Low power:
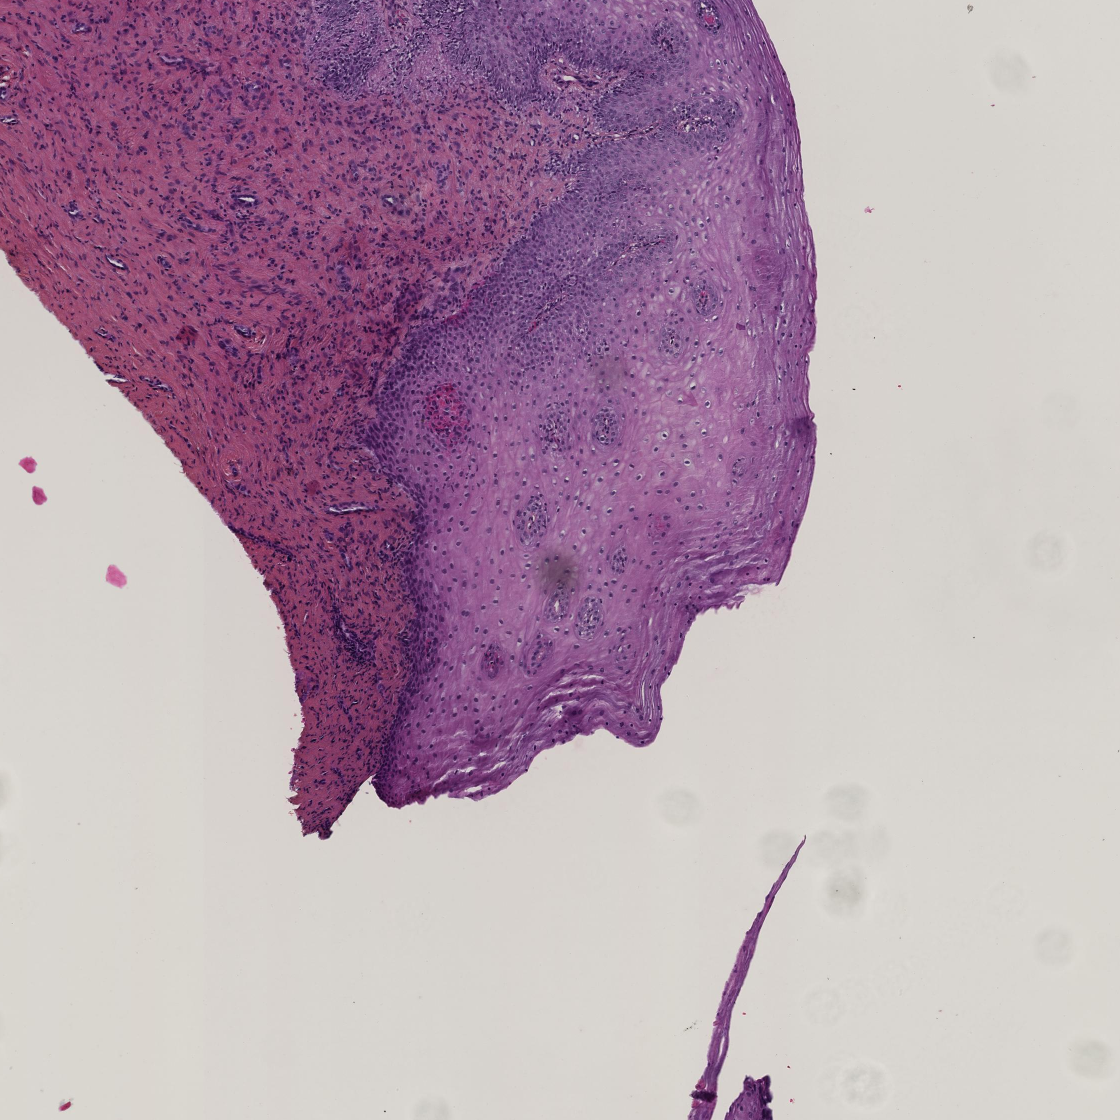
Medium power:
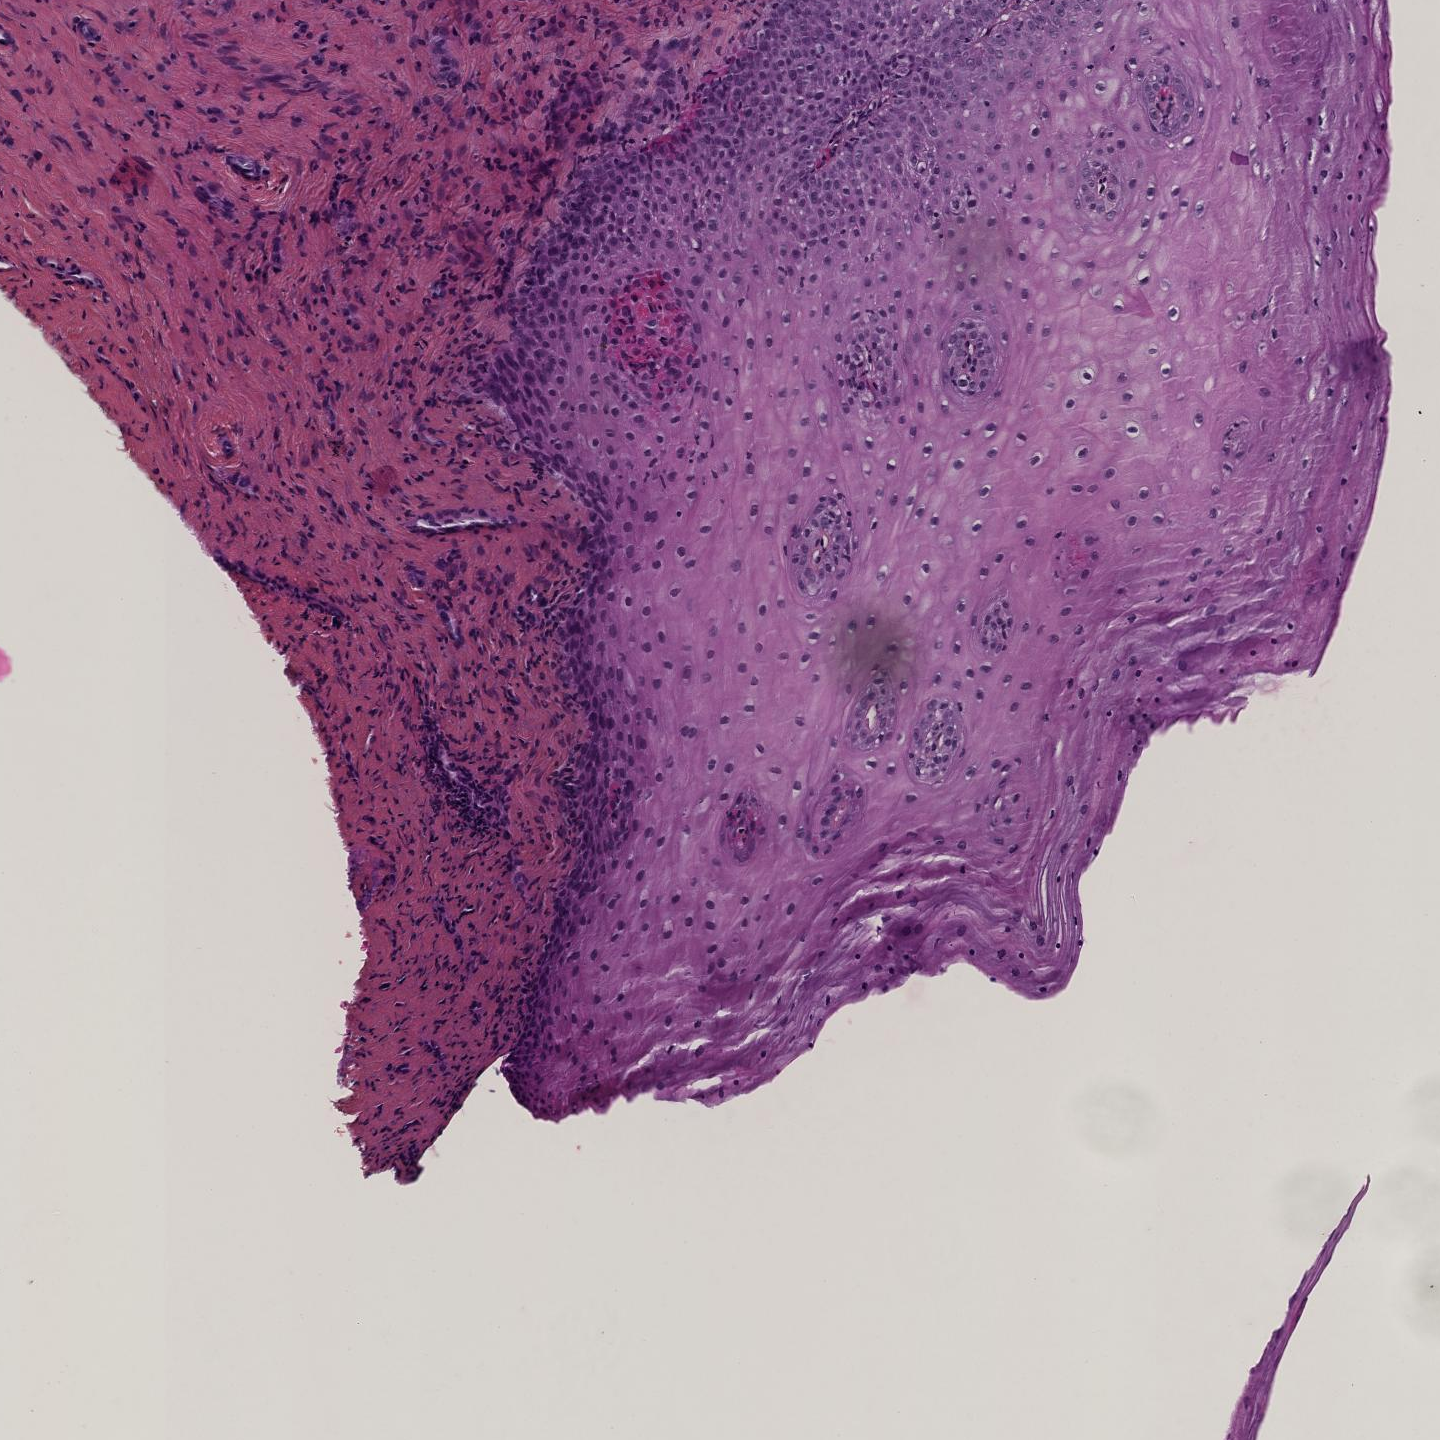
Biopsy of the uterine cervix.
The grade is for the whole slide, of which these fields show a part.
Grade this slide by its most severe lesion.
Benign (normal or subnormal).